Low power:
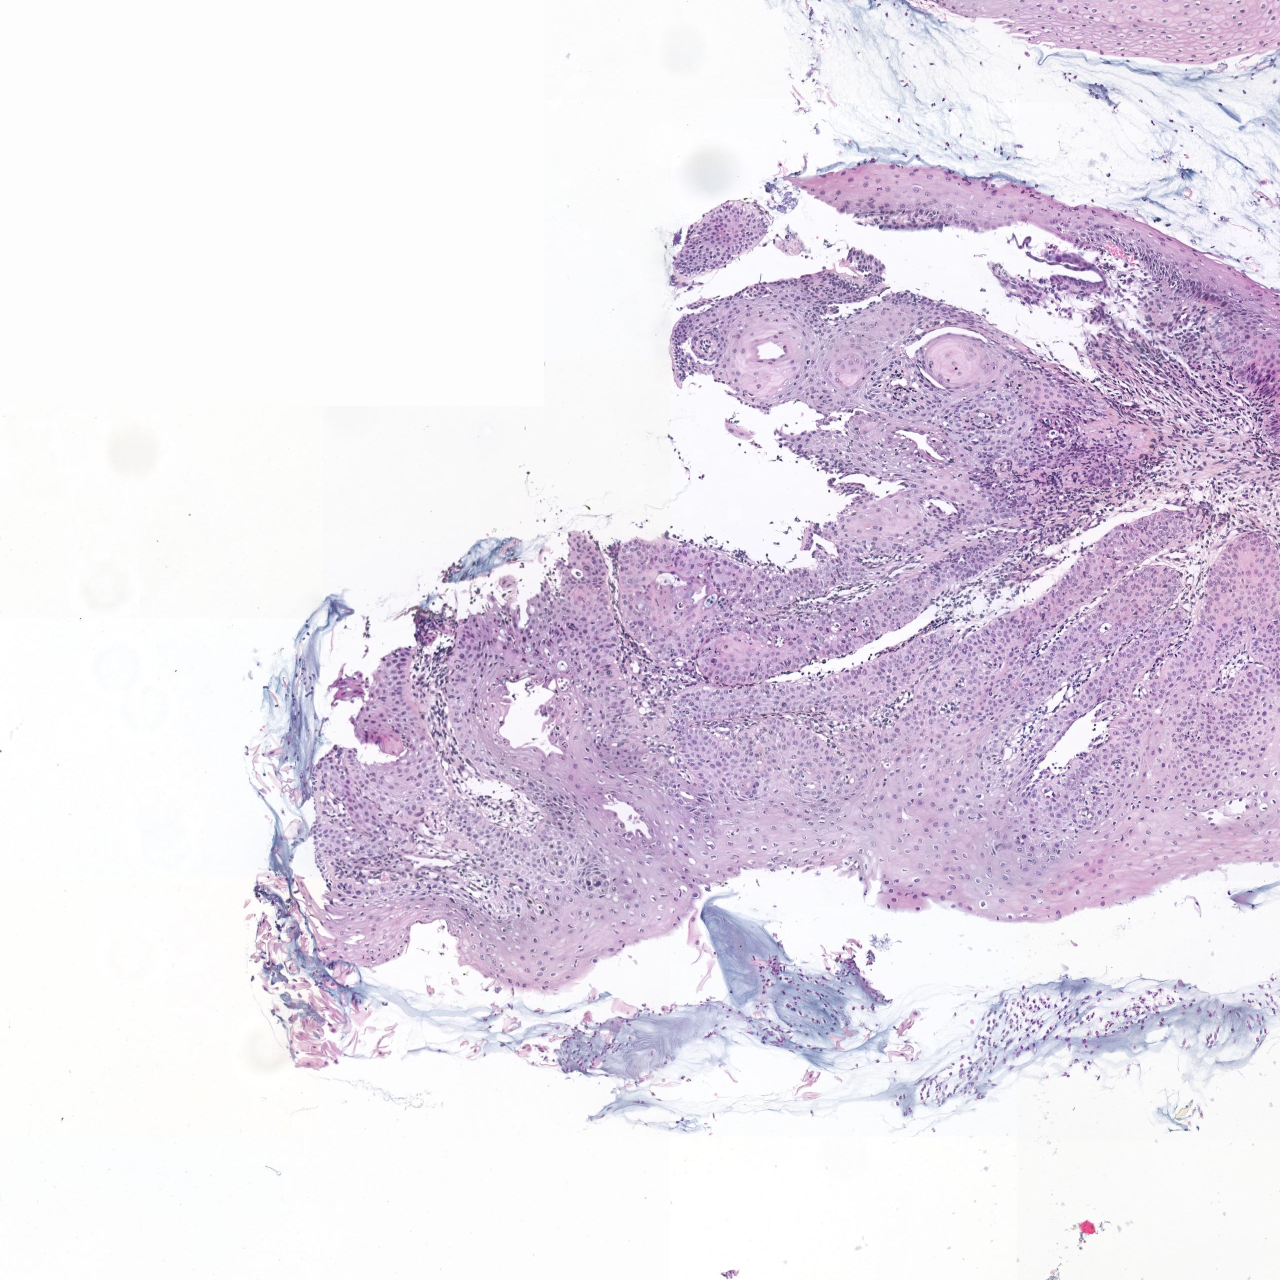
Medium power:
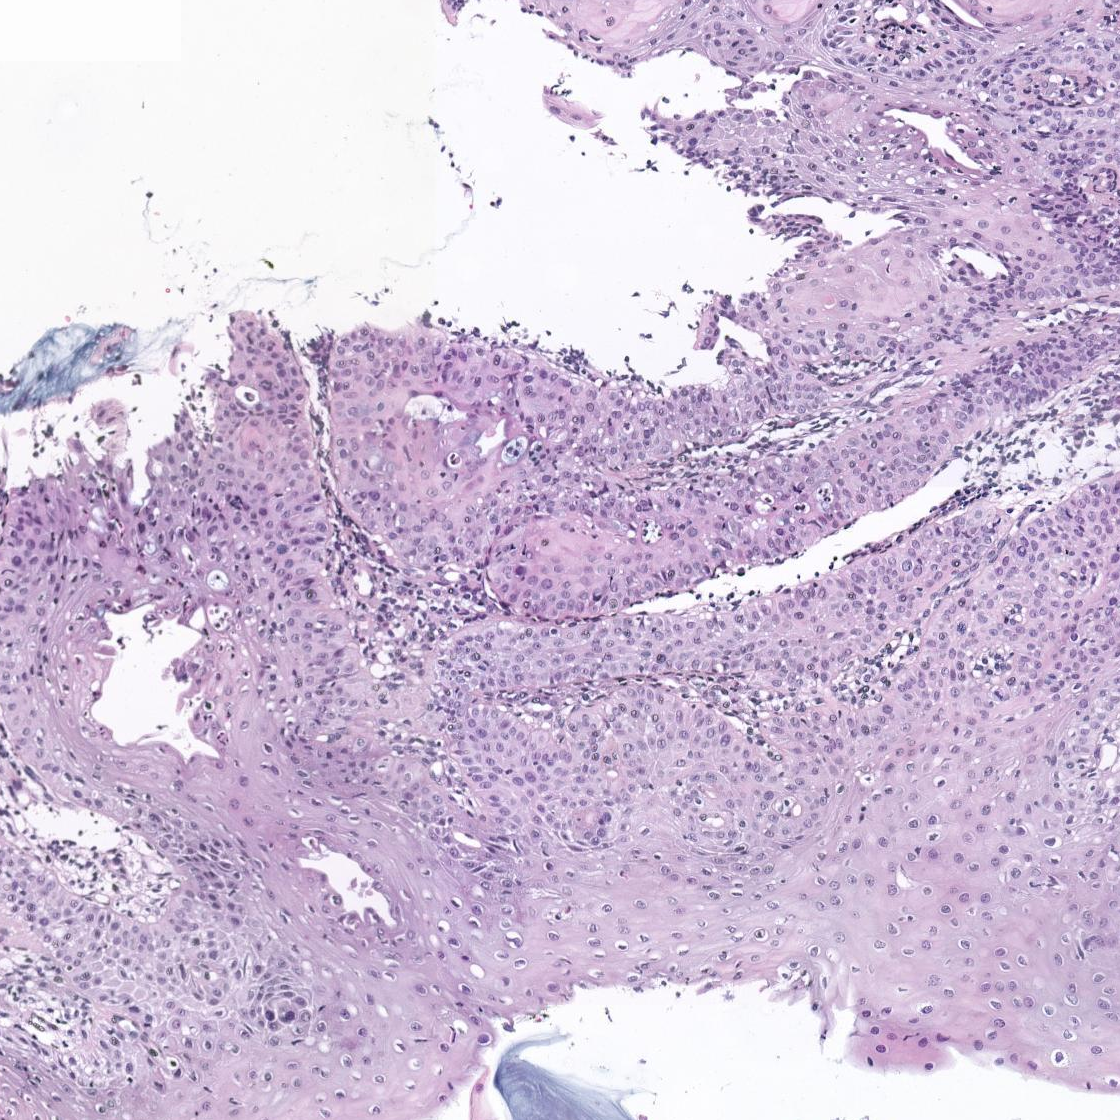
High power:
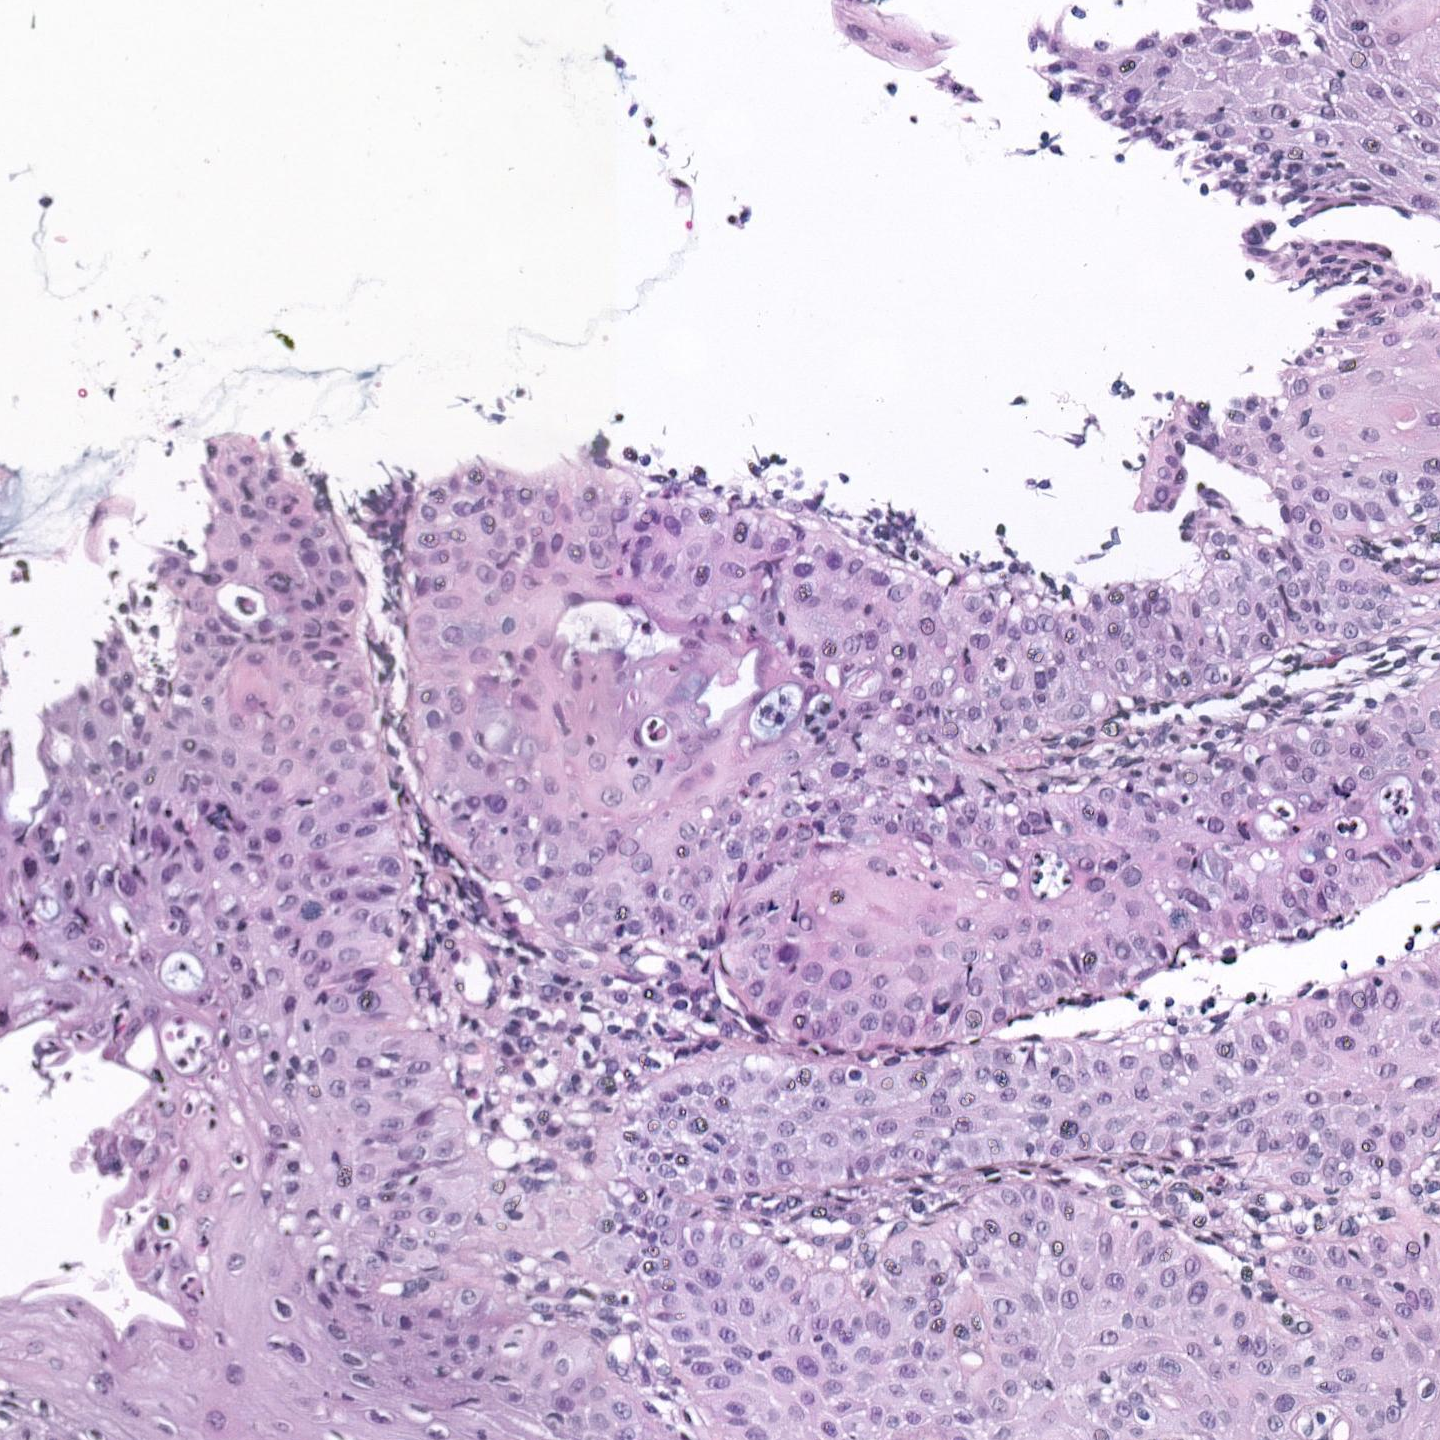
Biopsy of the uterine cervix.
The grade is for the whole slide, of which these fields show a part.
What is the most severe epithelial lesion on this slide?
Slide grade: low-grade squamous intraepithelial lesion.